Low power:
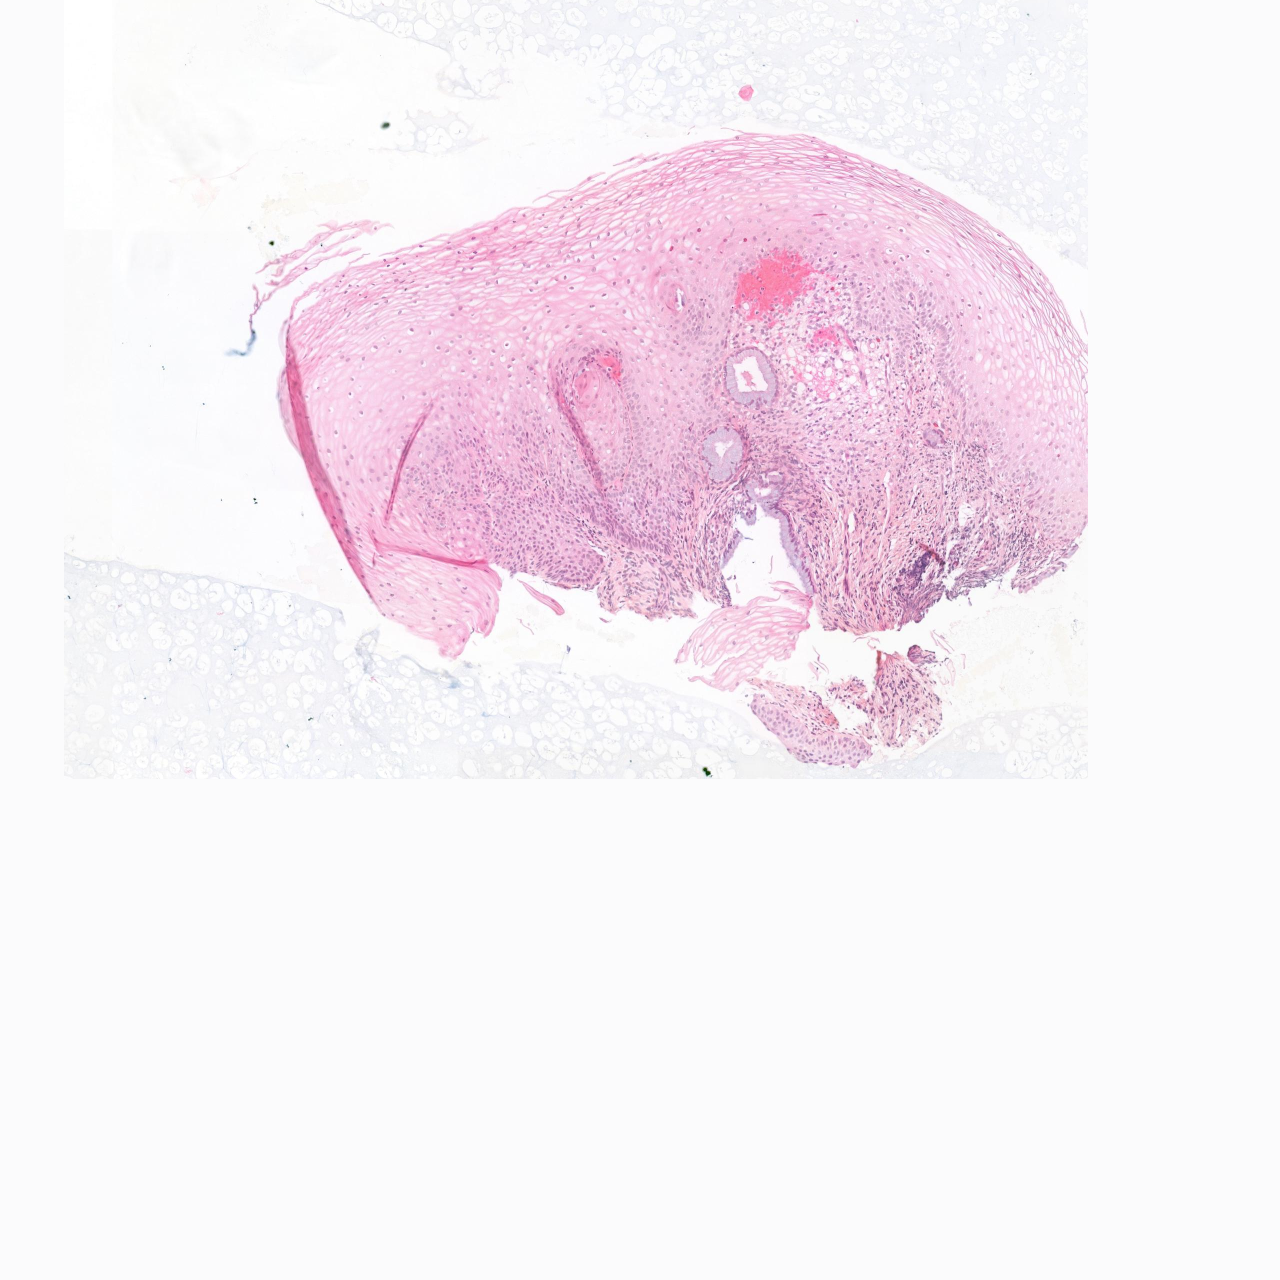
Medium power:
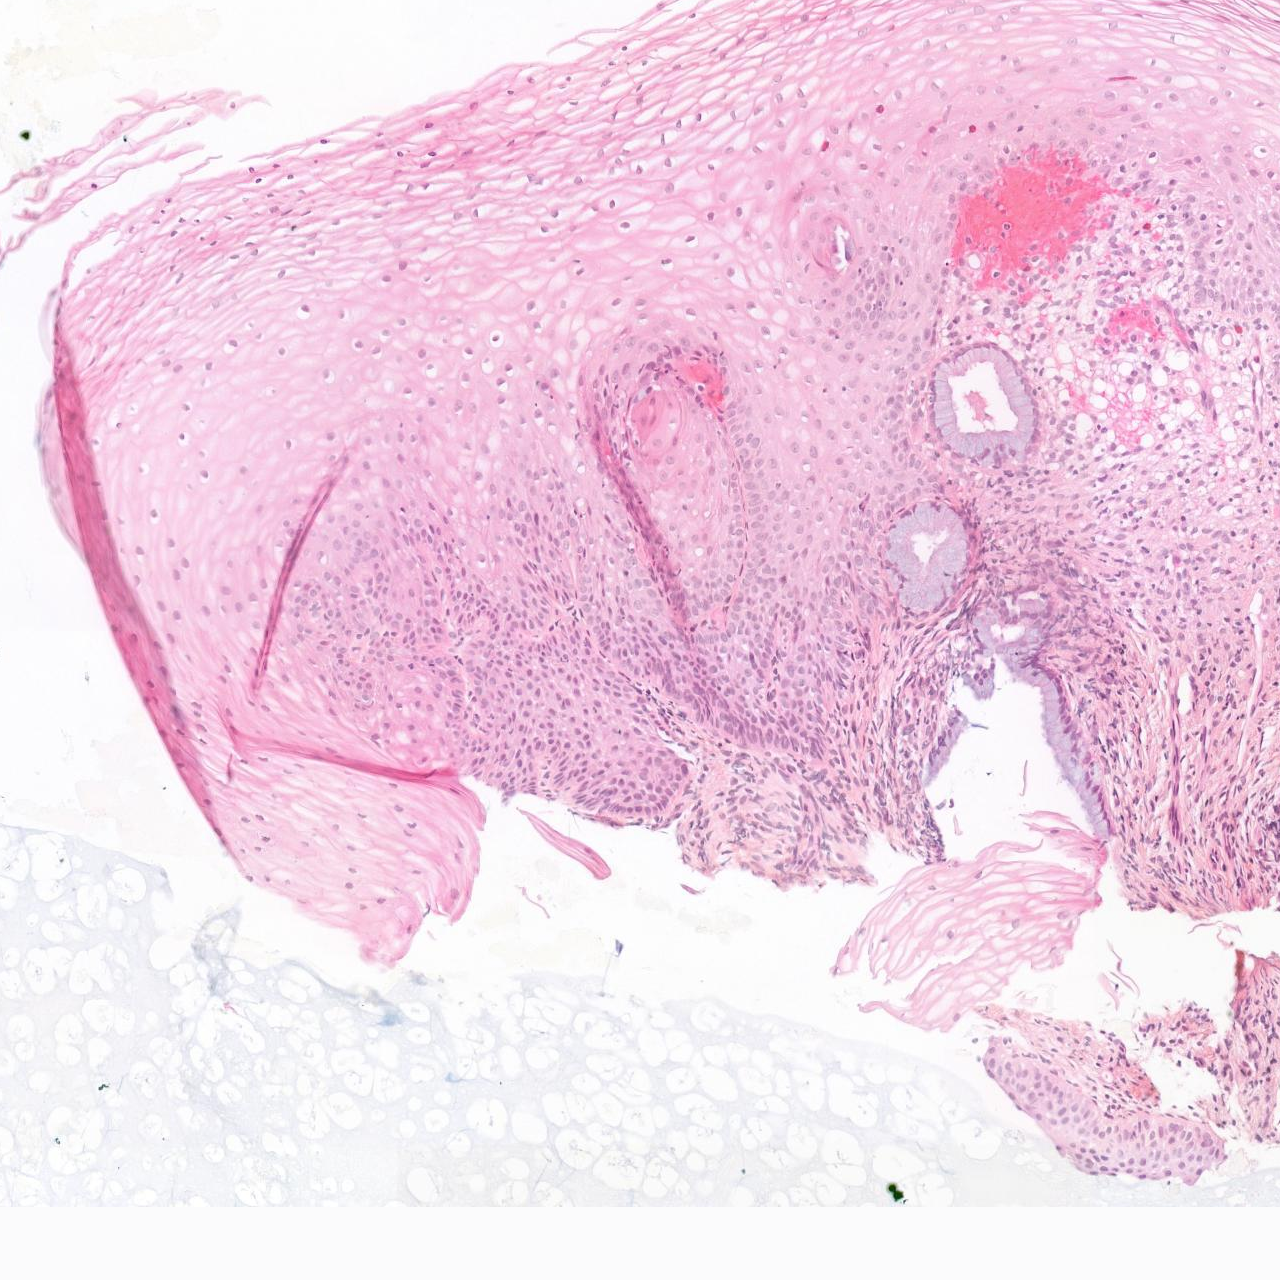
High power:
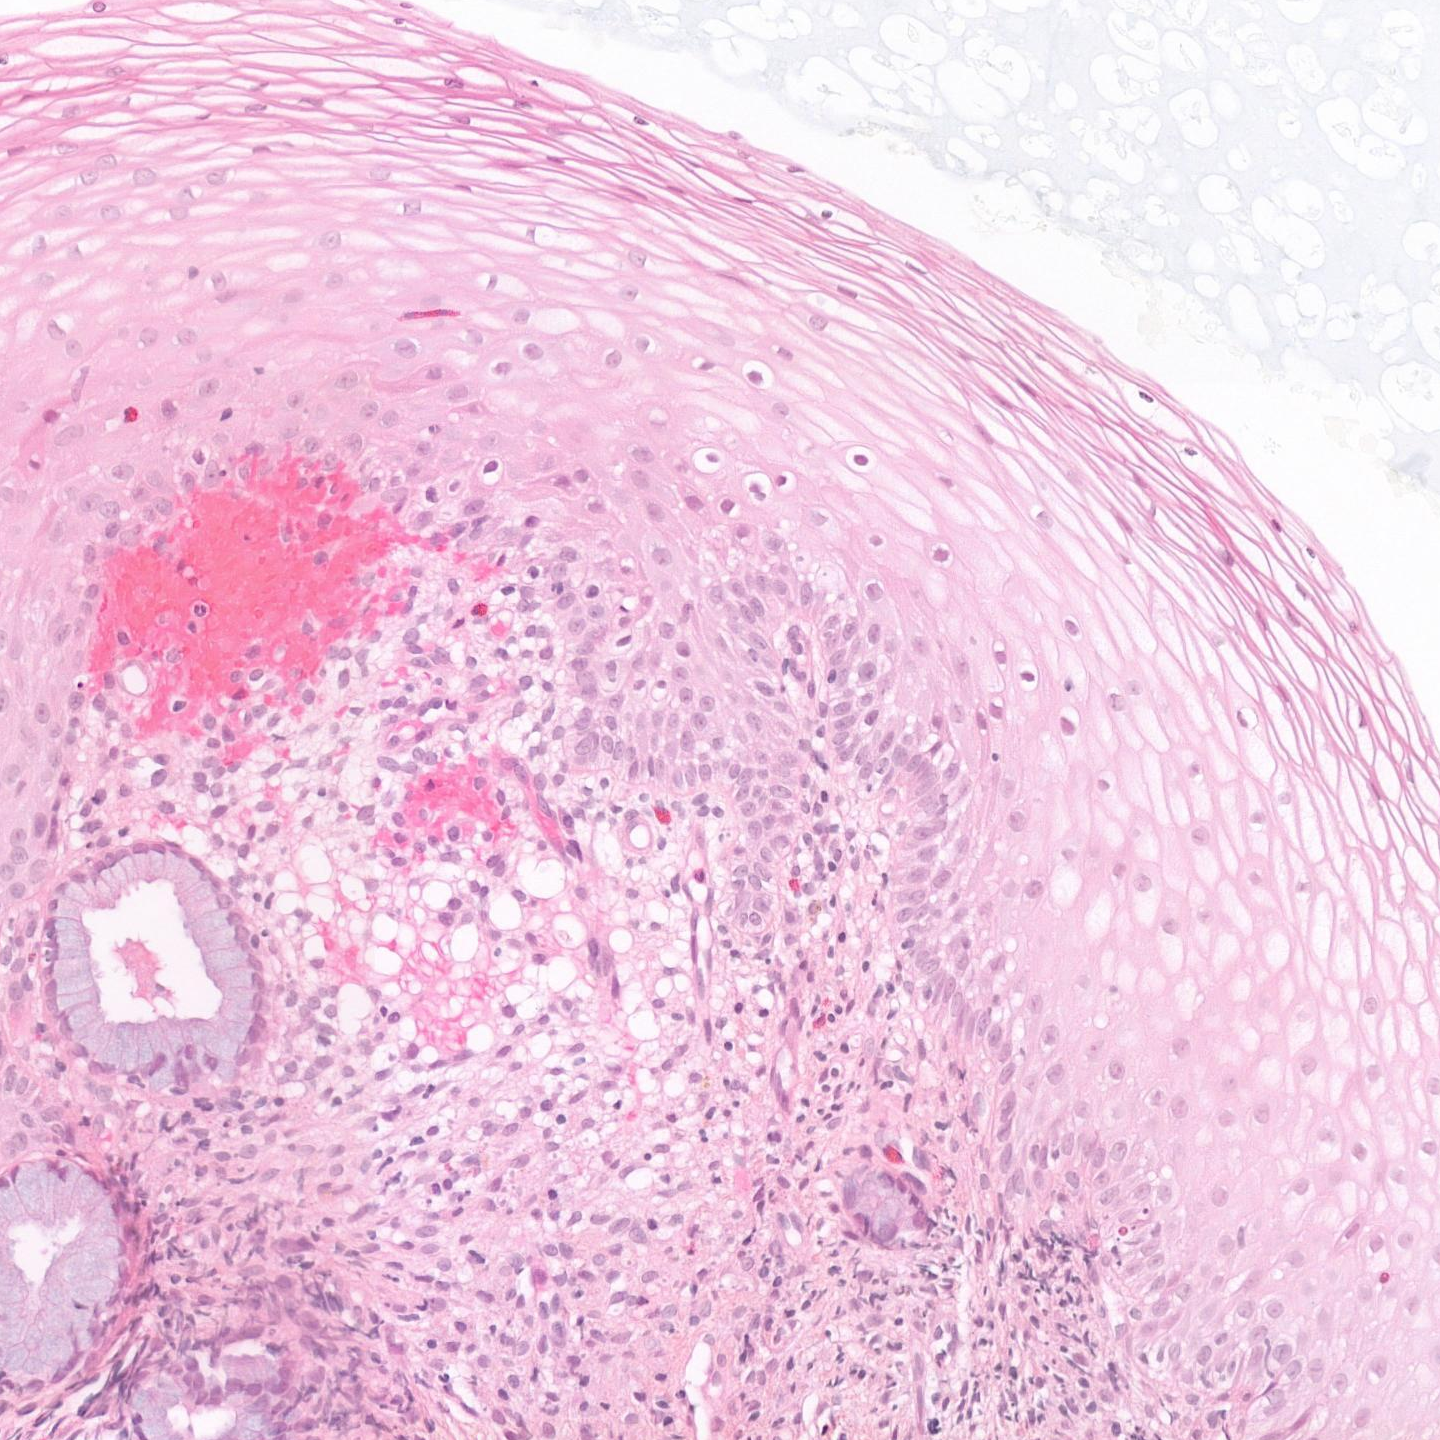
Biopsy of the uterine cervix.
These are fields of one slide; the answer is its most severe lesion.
Benign (normal or subnormal).